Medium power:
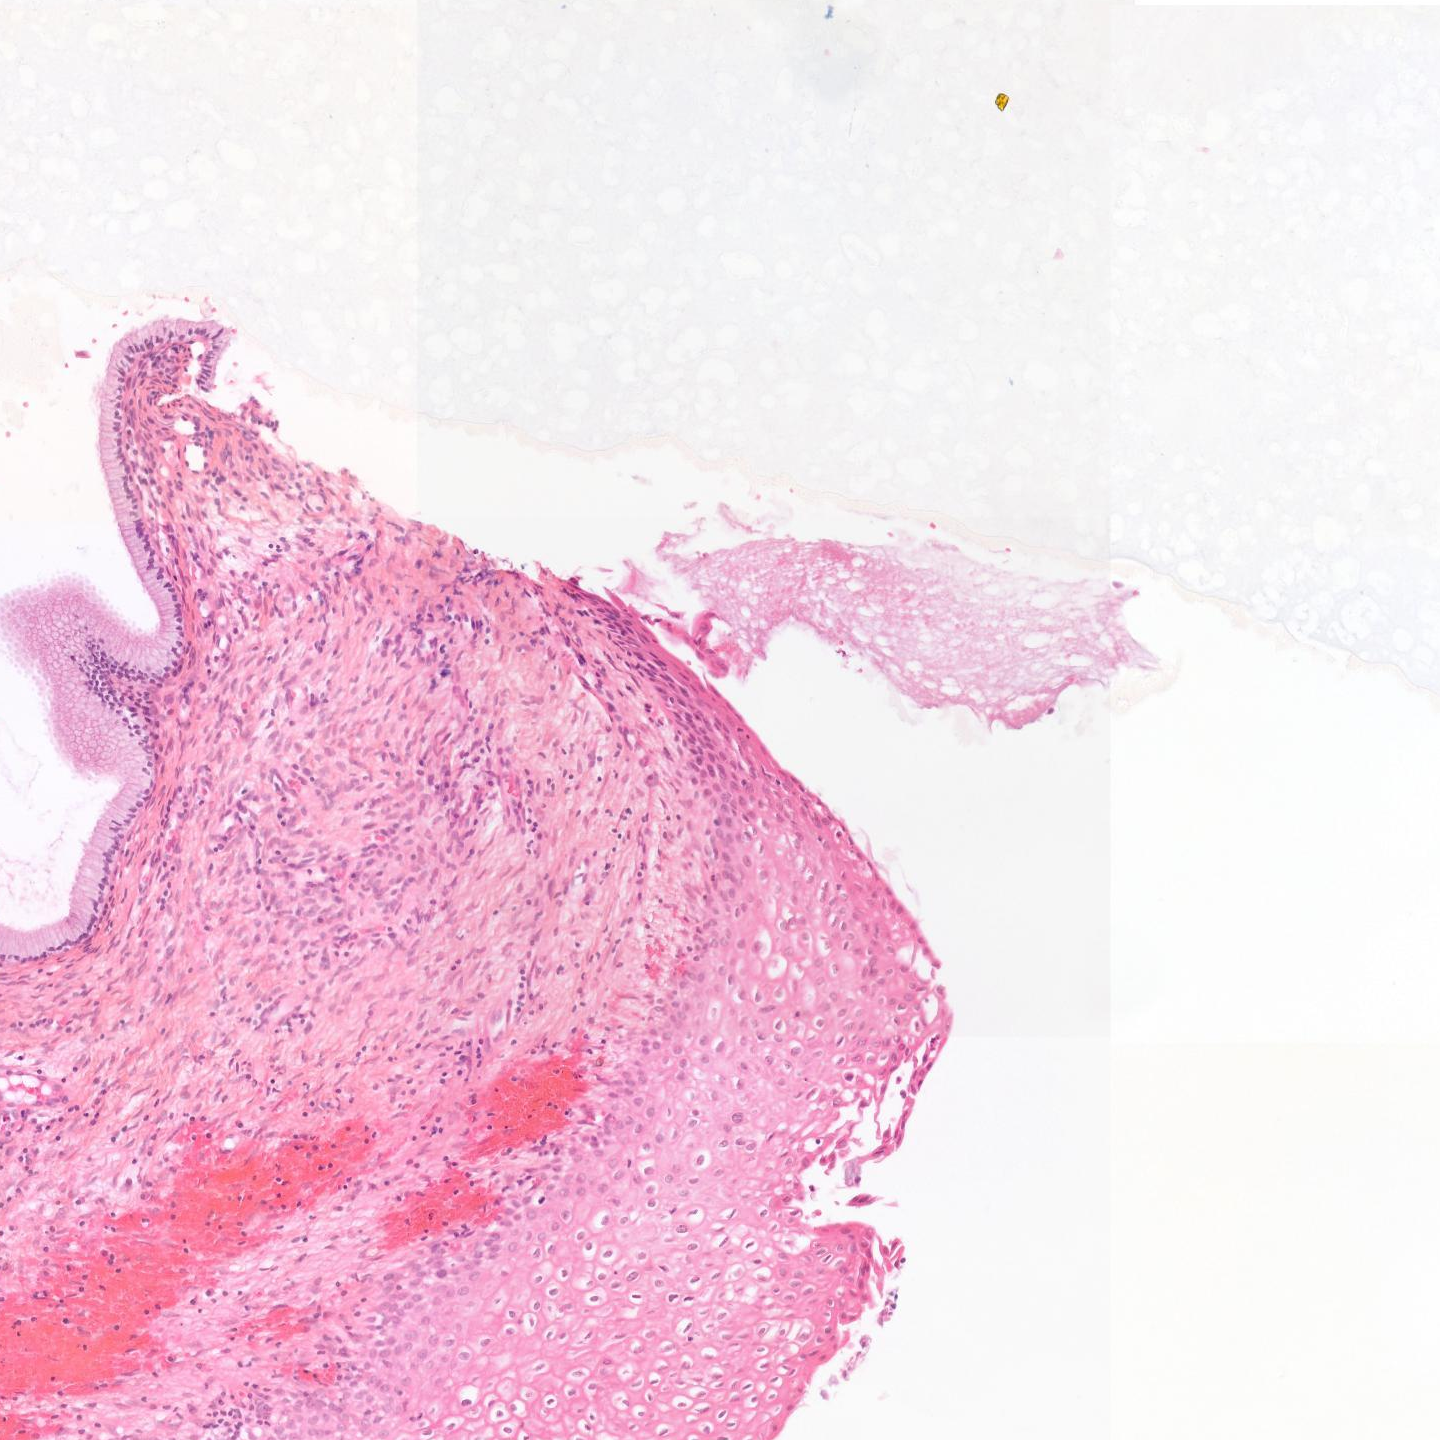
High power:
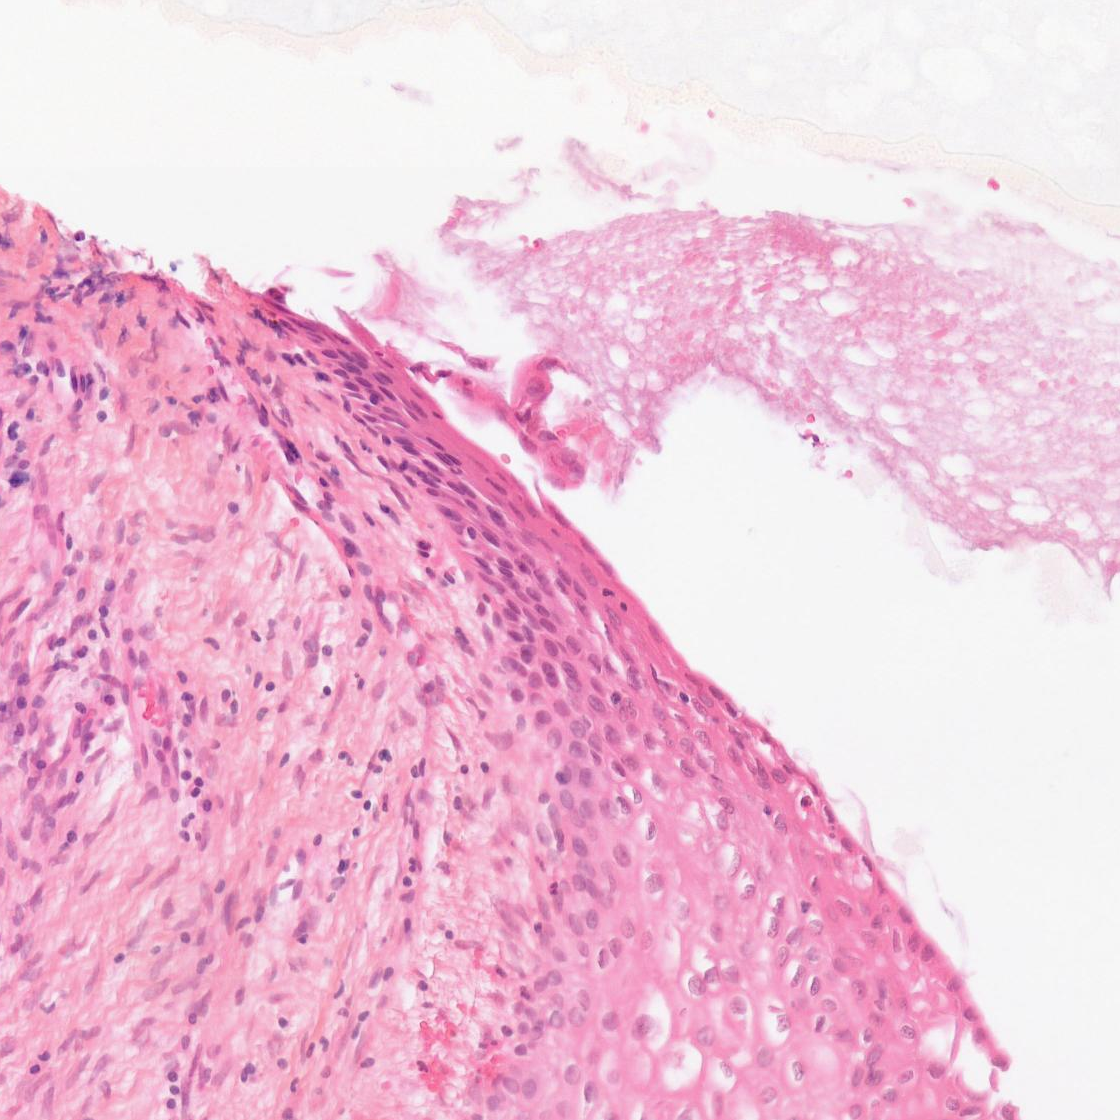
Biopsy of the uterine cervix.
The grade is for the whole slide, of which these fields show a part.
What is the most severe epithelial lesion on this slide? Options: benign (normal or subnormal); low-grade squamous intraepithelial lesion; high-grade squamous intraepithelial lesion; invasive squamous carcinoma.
Invasive squamous carcinoma.